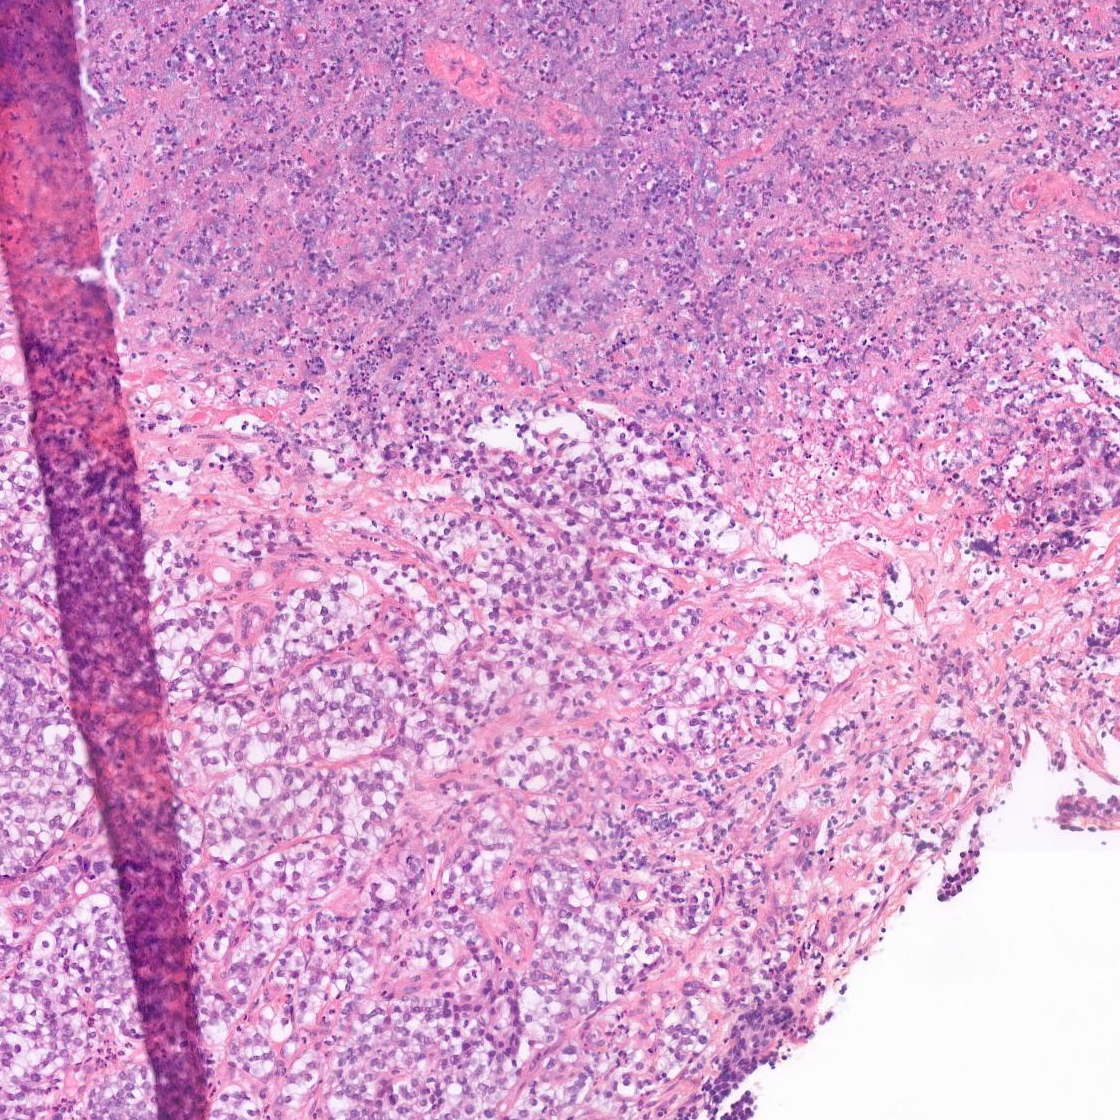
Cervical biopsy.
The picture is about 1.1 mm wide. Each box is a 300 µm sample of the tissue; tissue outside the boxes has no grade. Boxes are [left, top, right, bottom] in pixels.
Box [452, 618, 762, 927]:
Invasive cancer (squamous carcinoma).